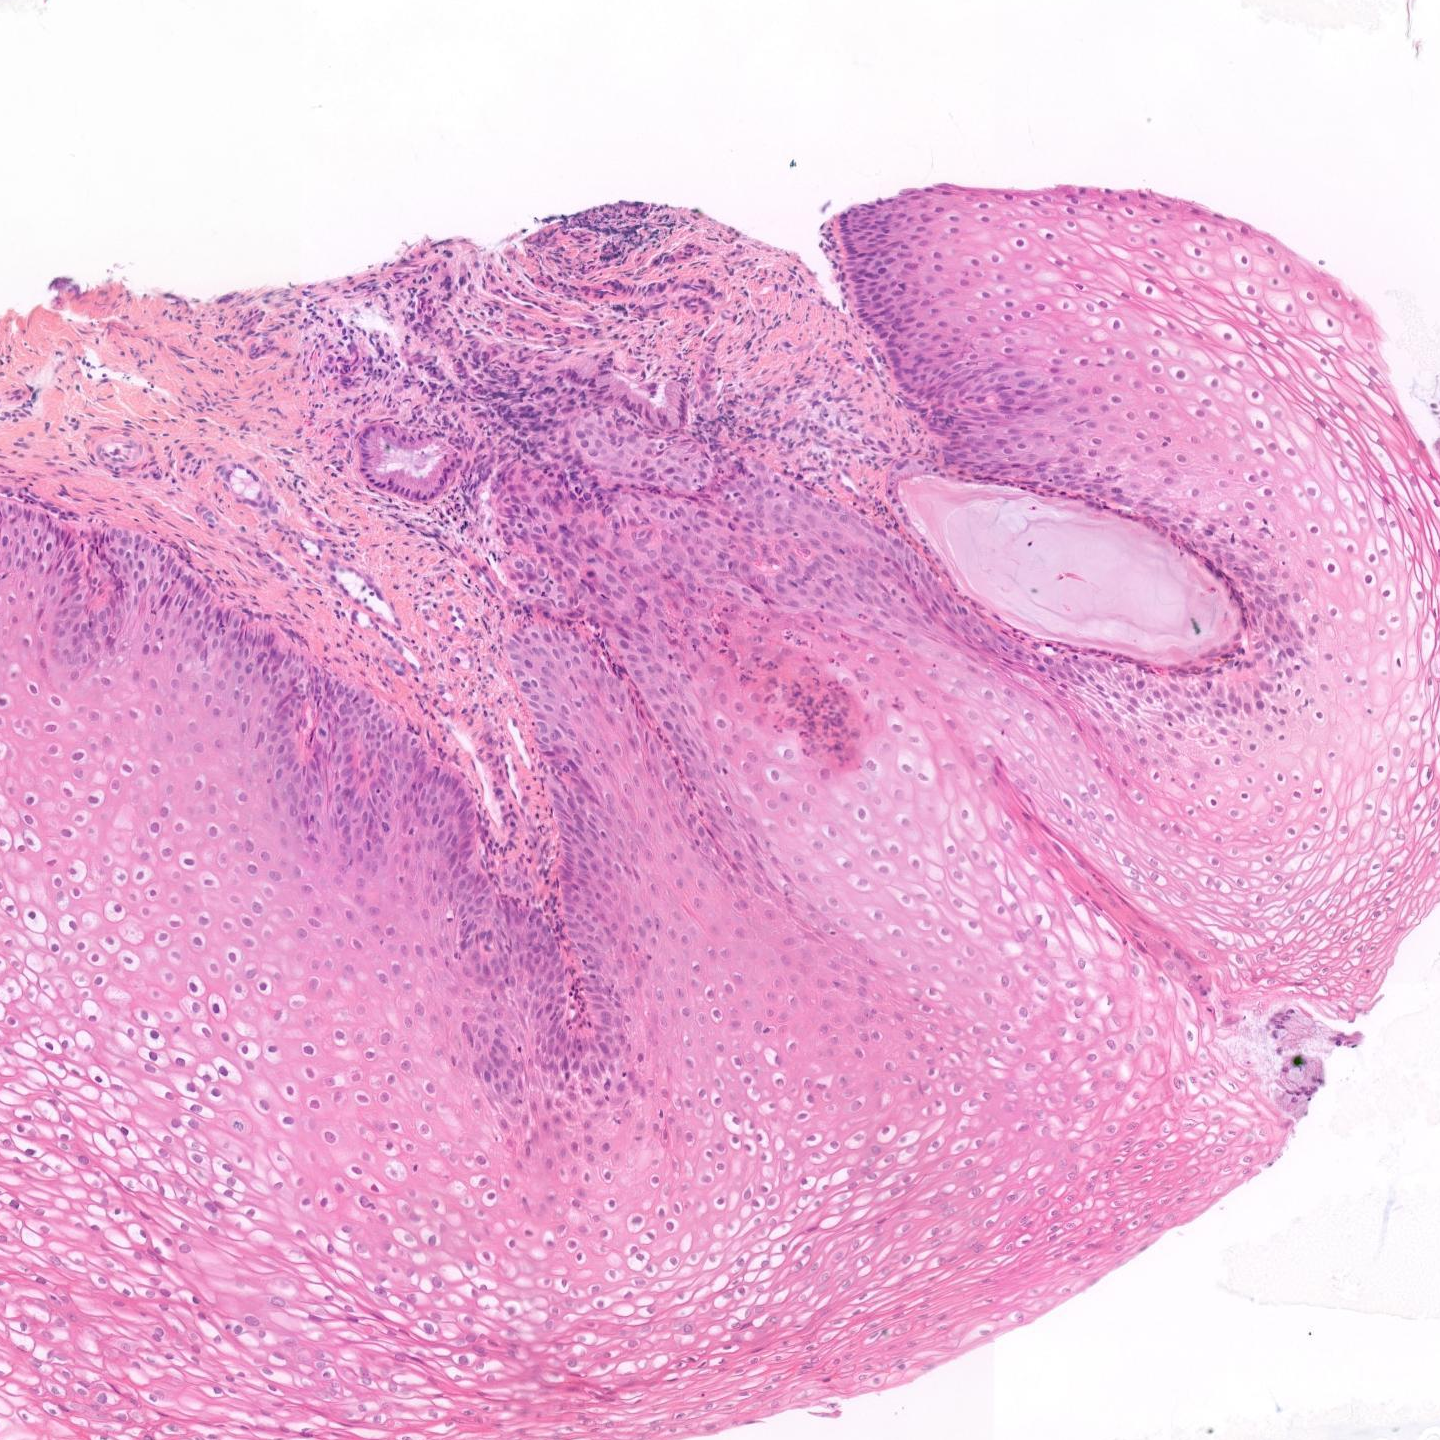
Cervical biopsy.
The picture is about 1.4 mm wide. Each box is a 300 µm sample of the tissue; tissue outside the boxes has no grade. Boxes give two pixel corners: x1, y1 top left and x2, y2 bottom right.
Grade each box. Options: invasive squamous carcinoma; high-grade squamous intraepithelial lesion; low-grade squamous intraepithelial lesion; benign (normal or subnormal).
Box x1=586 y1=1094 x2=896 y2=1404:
Low-grade squamous intraepithelial lesion.
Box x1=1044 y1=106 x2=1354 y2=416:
Benign (normal or subnormal).
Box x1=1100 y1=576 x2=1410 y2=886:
Benign (normal or subnormal).